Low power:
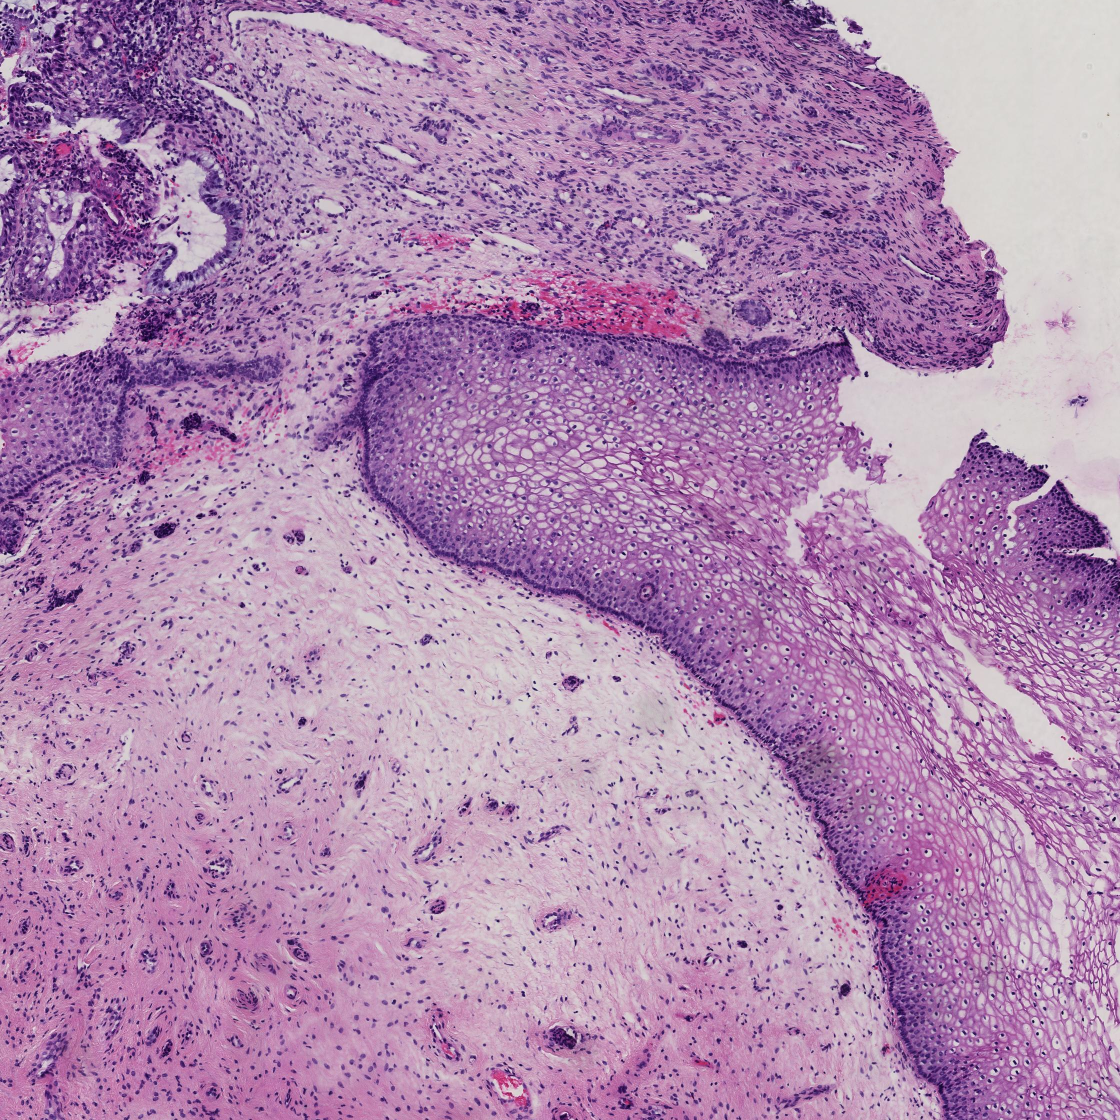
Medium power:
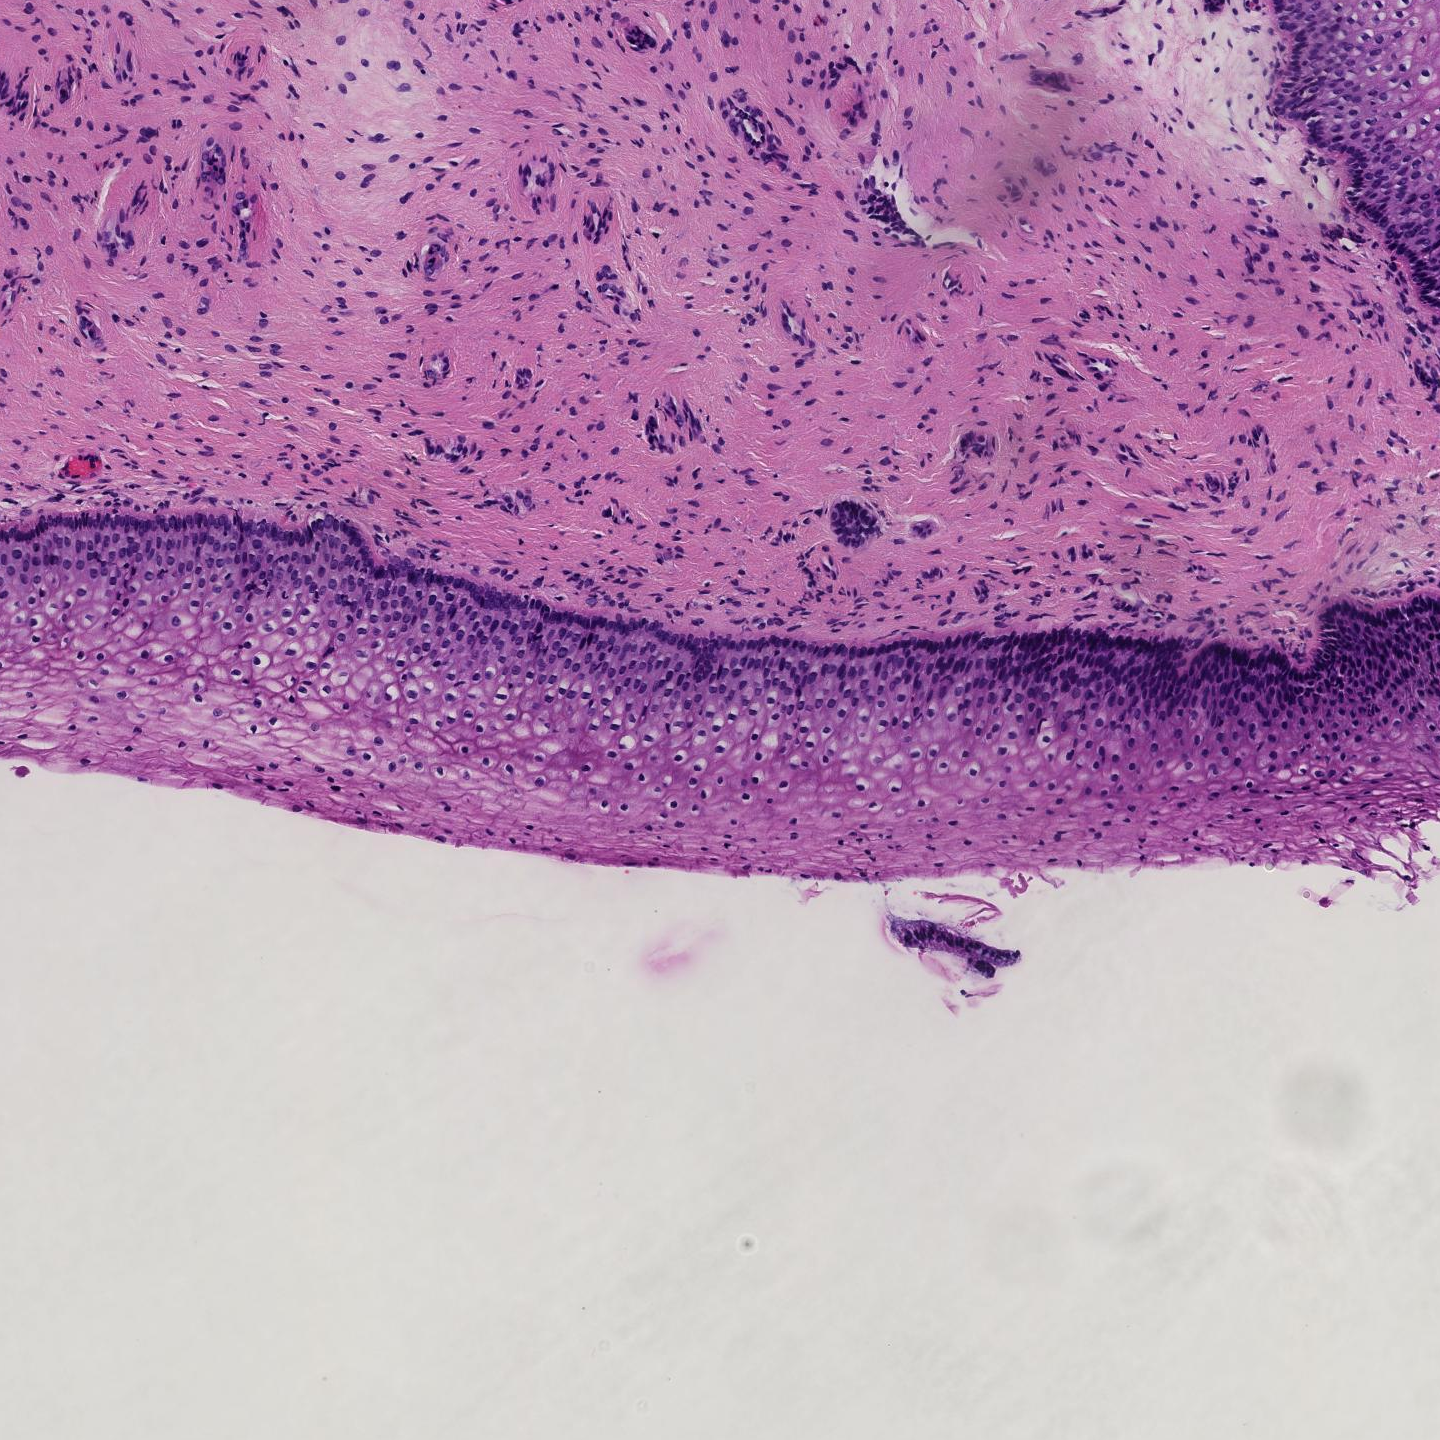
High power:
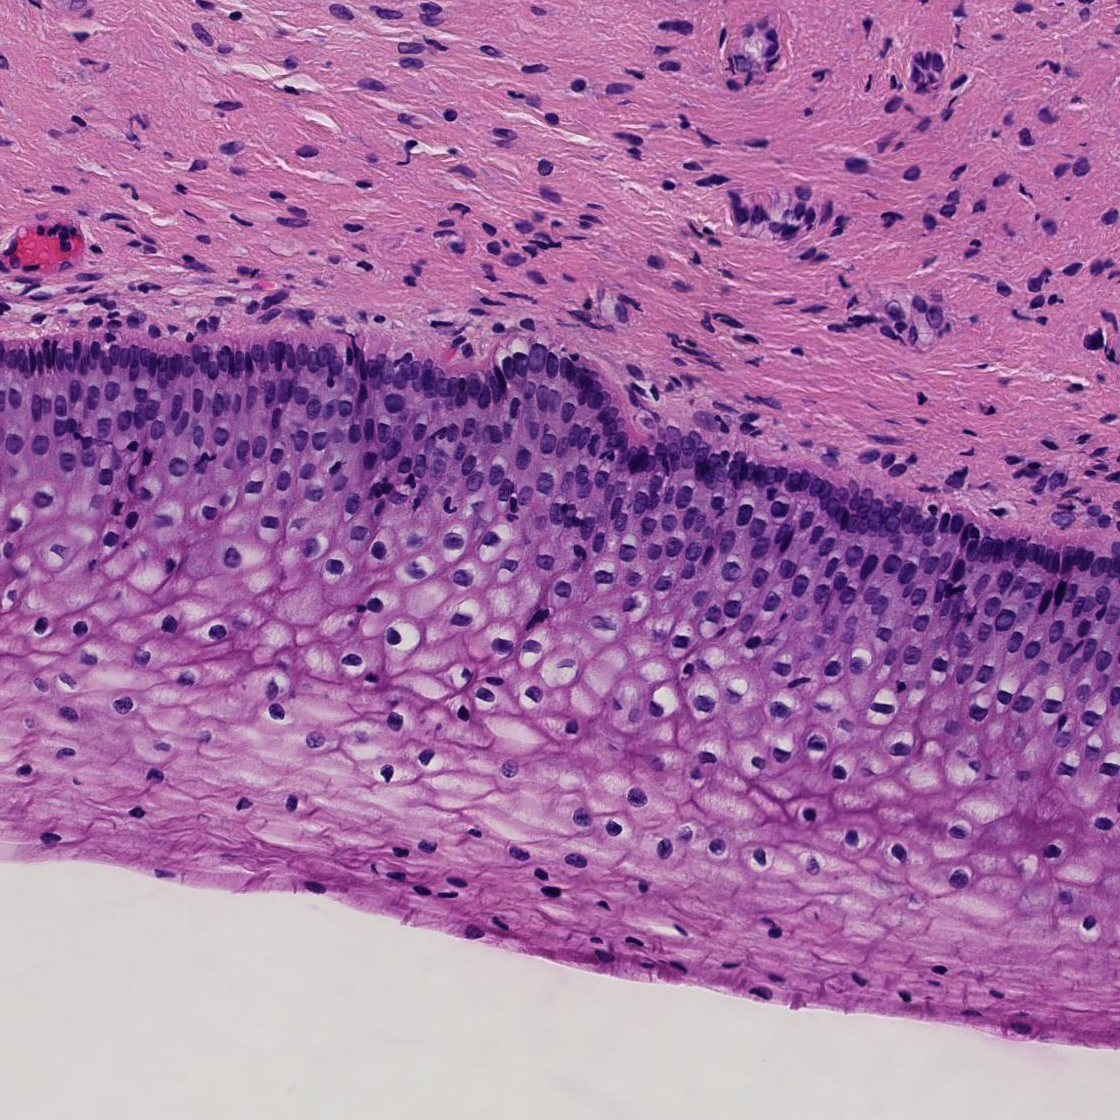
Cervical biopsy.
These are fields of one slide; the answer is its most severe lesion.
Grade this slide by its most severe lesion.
Benign (normal or subnormal).